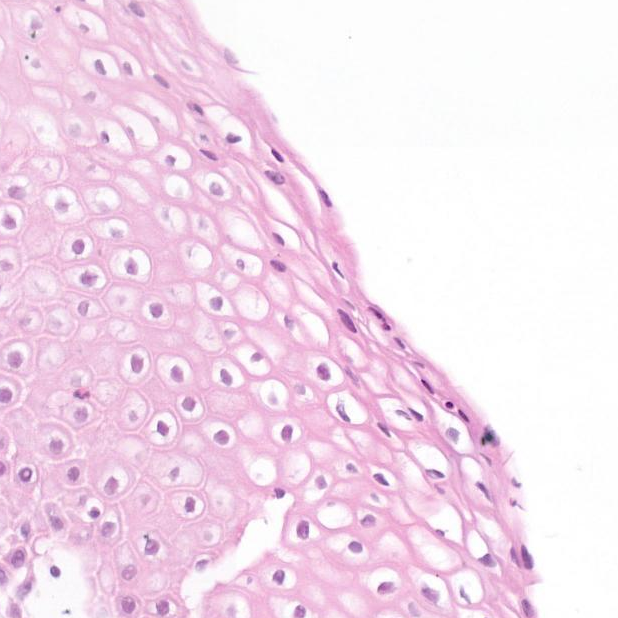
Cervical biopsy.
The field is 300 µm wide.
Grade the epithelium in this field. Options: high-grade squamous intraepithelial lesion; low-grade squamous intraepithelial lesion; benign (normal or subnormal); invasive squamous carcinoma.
Low-grade squamous intraepithelial lesion.